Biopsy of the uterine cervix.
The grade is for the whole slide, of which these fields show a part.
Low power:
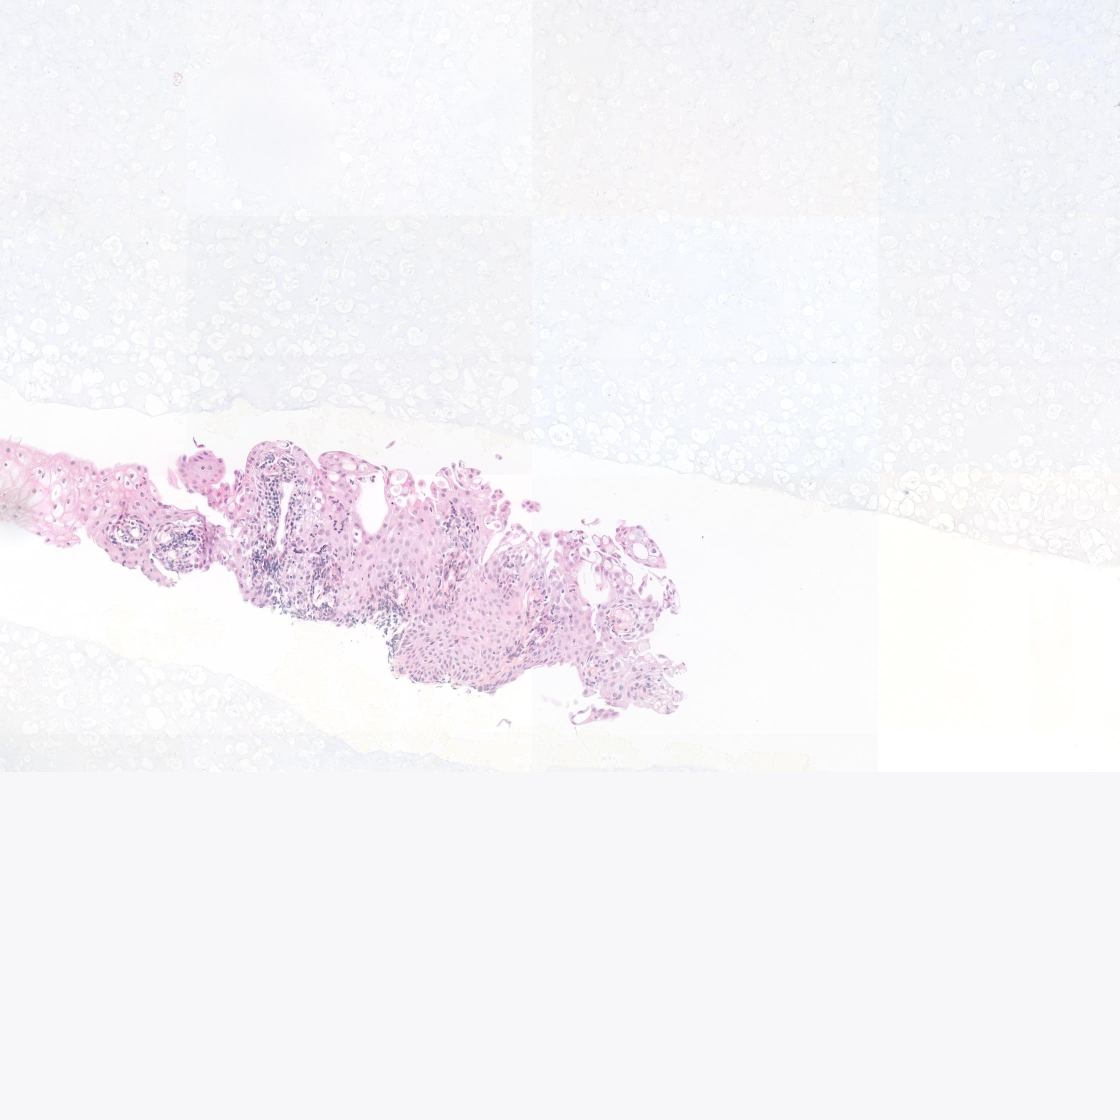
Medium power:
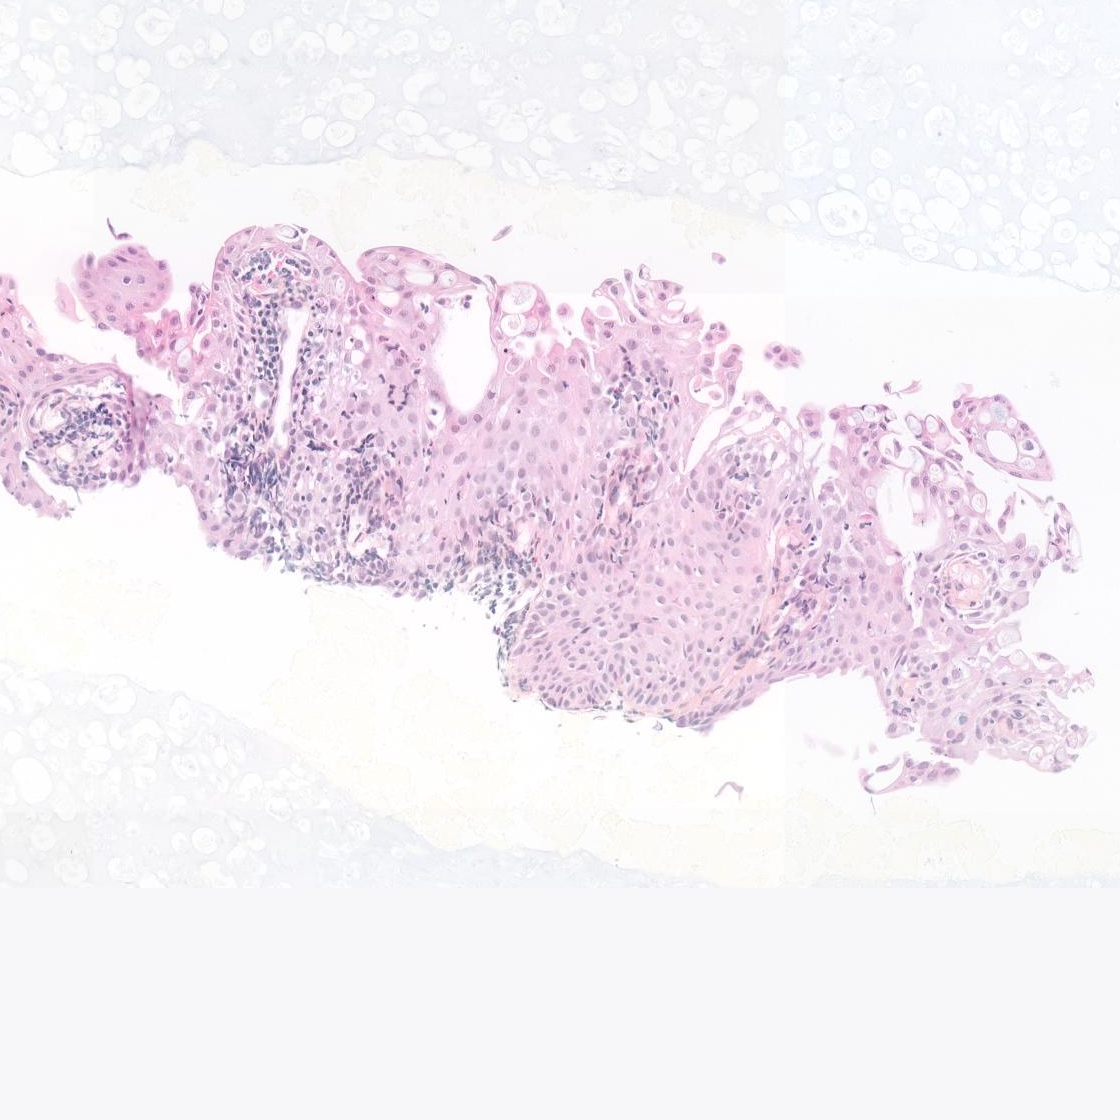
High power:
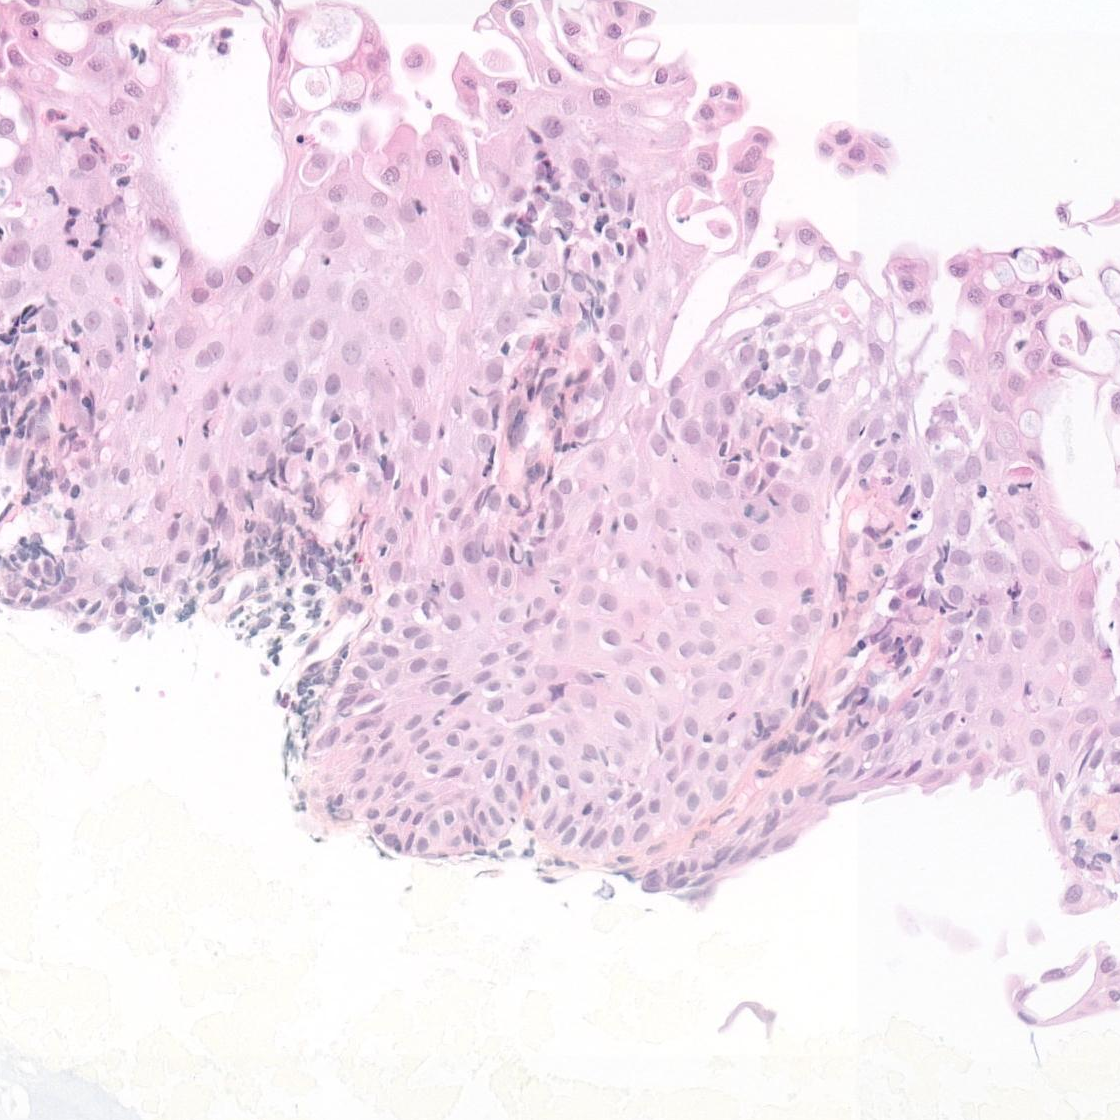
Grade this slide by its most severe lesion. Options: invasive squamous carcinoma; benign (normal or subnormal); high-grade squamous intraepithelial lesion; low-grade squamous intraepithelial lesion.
Benign (normal or subnormal).